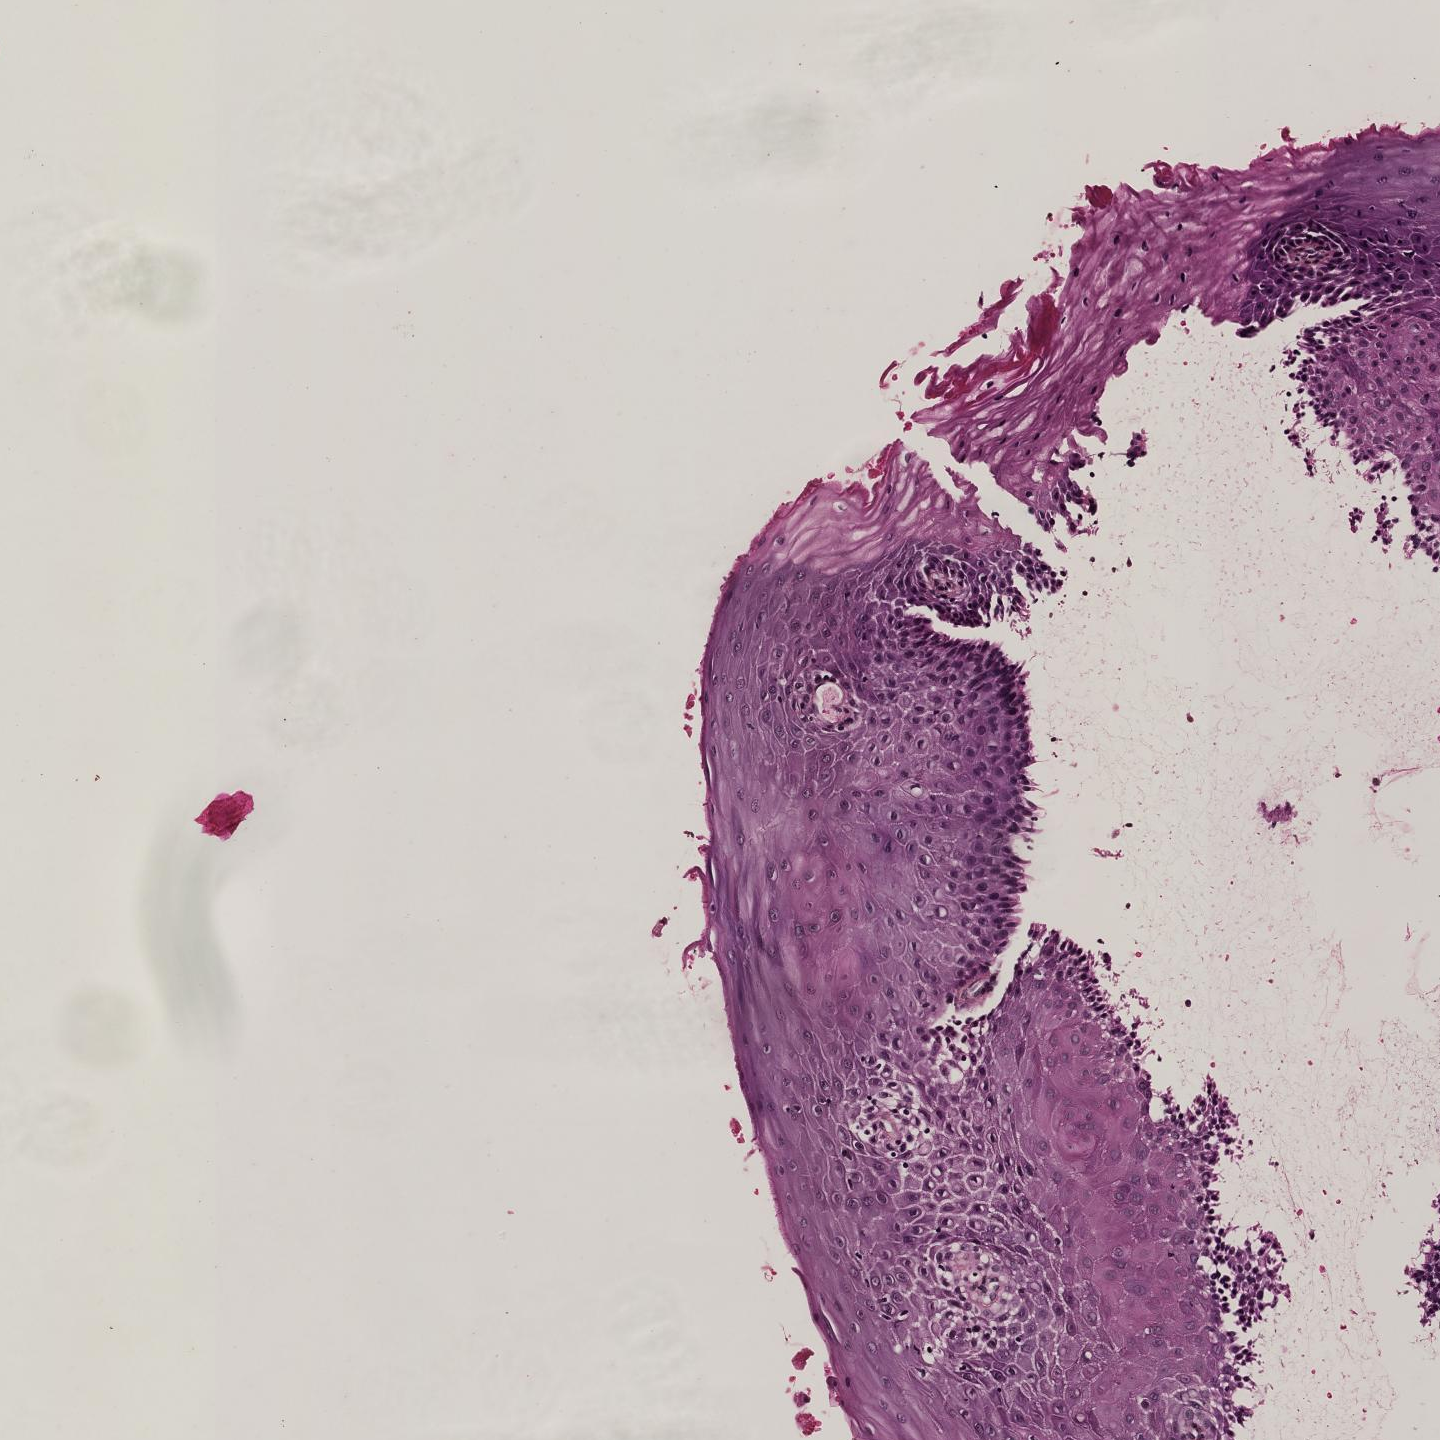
Biopsy of the uterine cervix.
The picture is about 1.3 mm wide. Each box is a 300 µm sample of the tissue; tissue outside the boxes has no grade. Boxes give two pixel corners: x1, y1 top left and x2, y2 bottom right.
Benign (normal or subnormal): x1=685 y1=727 x2=1017 y2=1059; x1=685 y1=727 x2=1017 y2=1059